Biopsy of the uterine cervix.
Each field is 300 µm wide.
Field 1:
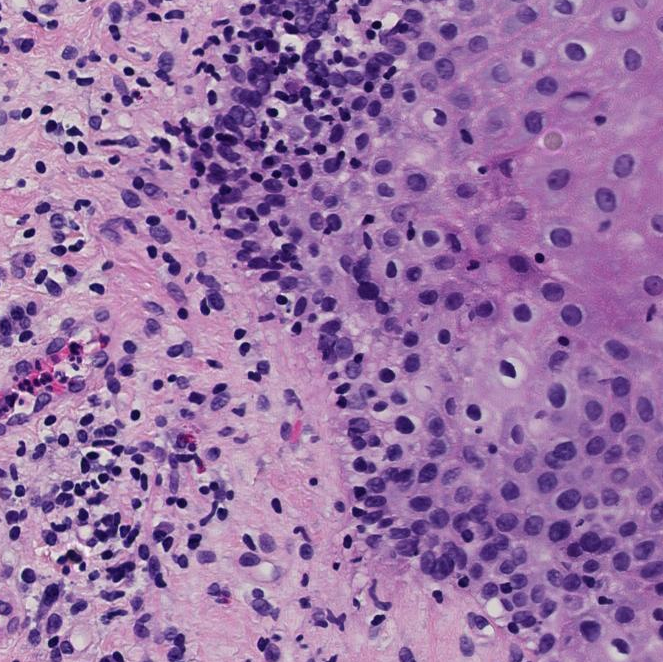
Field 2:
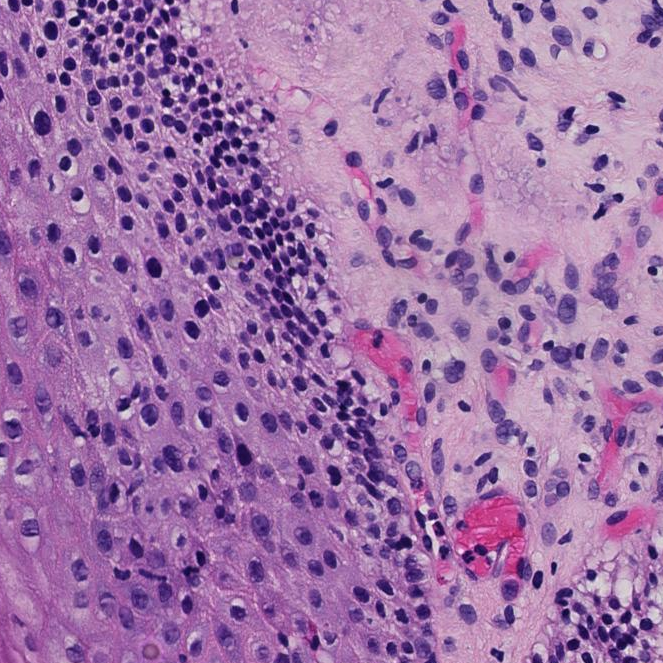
Field 1: benign.
Field 2: benign.